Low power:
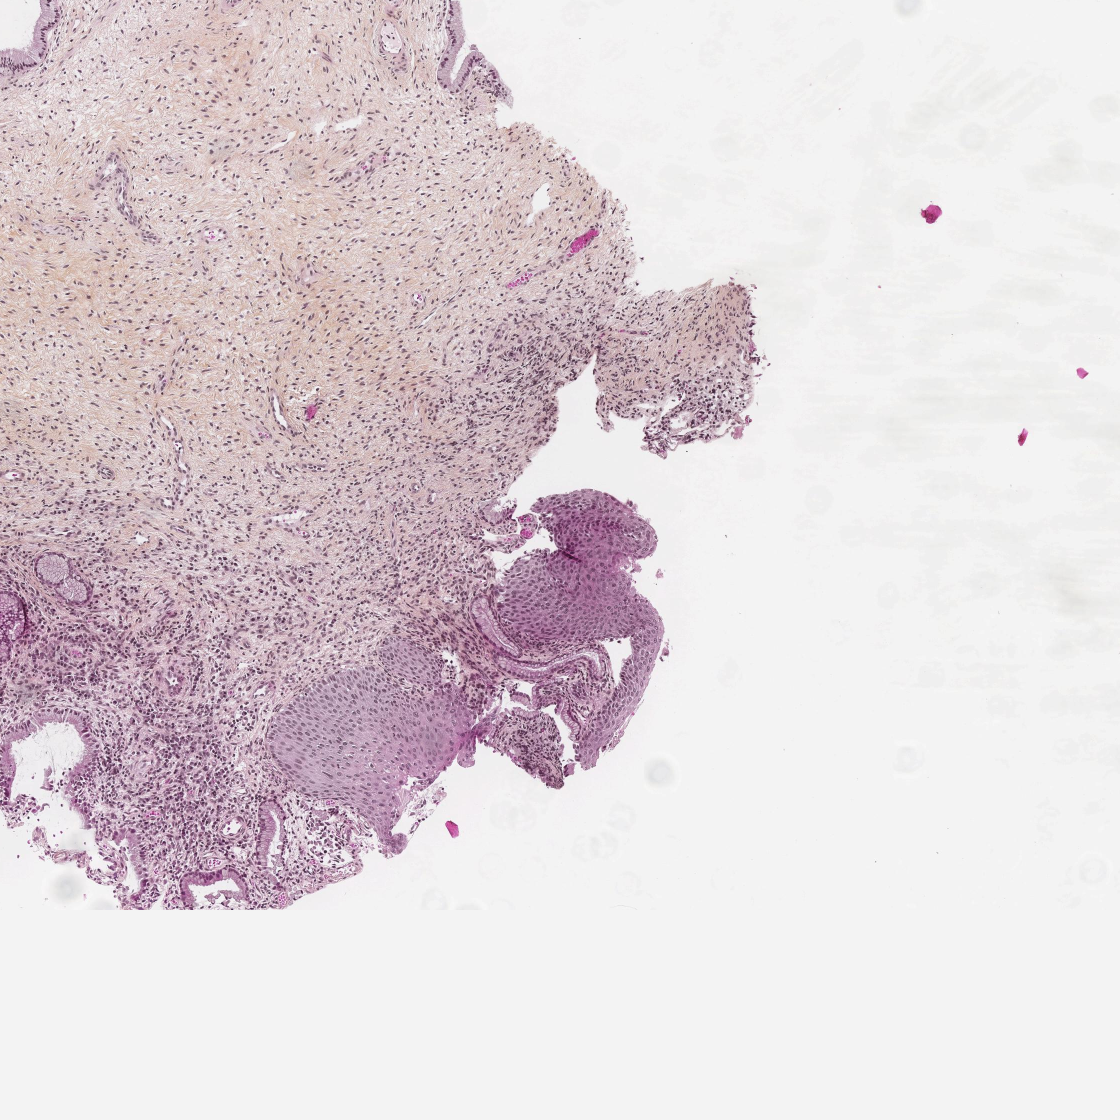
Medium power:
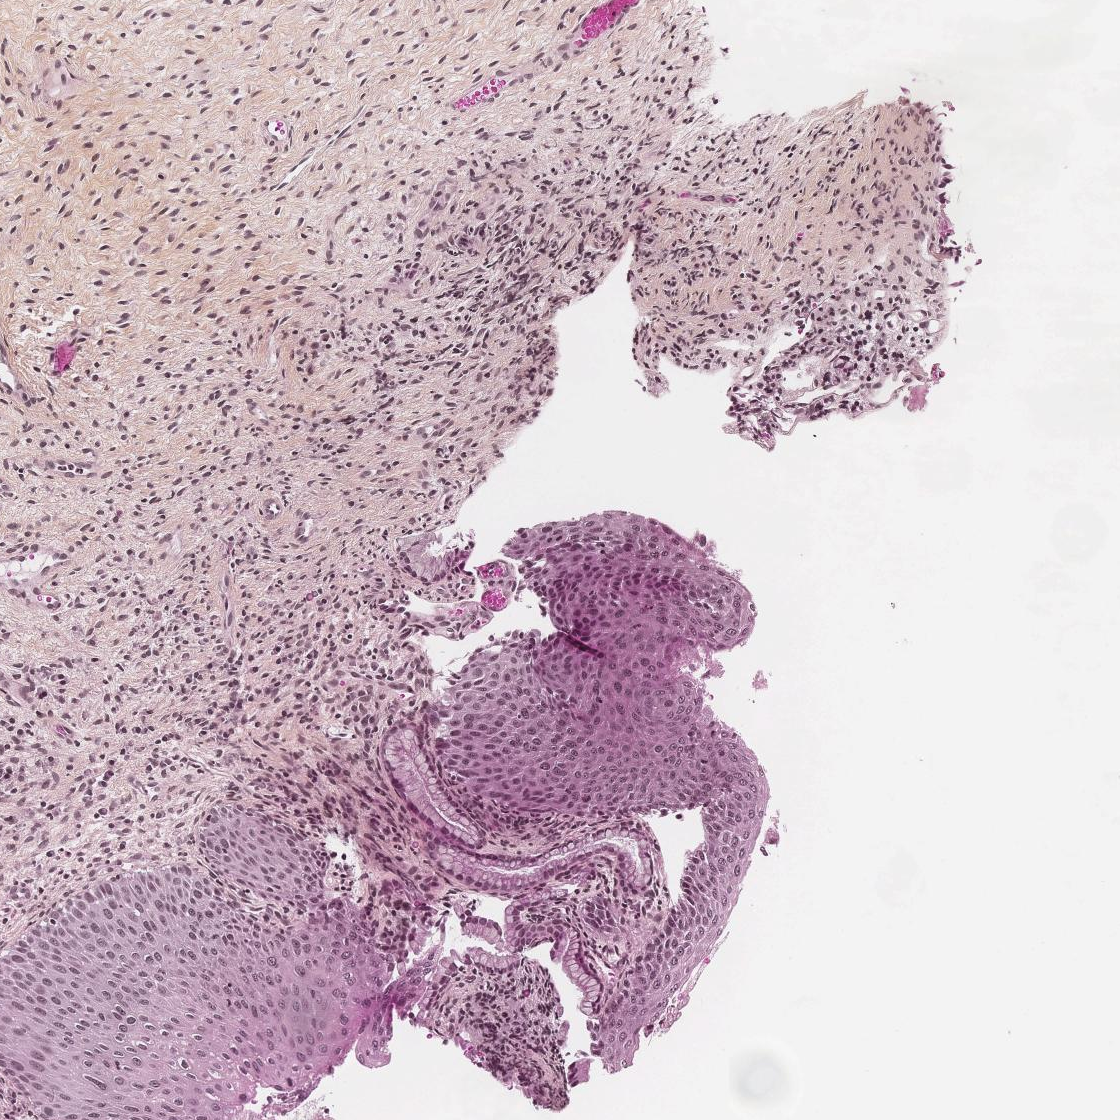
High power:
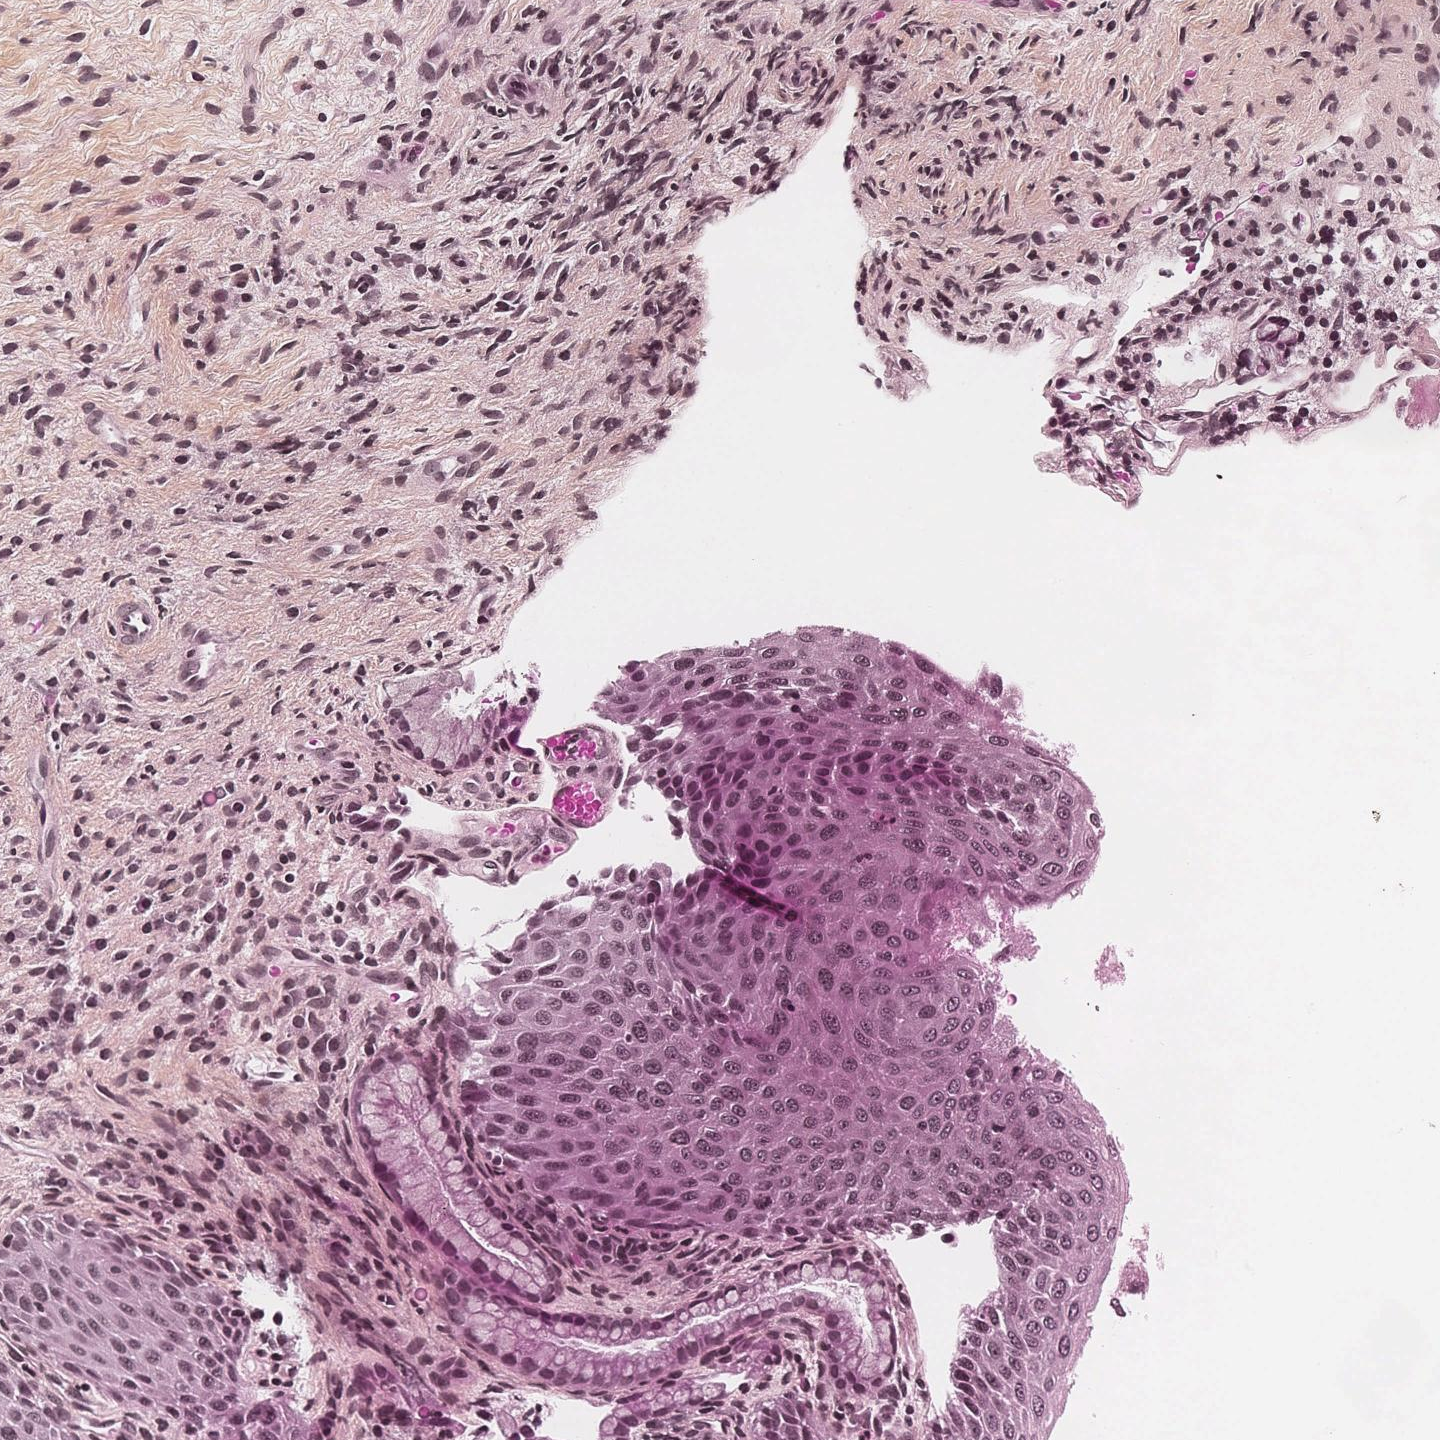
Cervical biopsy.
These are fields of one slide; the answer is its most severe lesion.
Slide grade: high-grade squamous intraepithelial lesion.